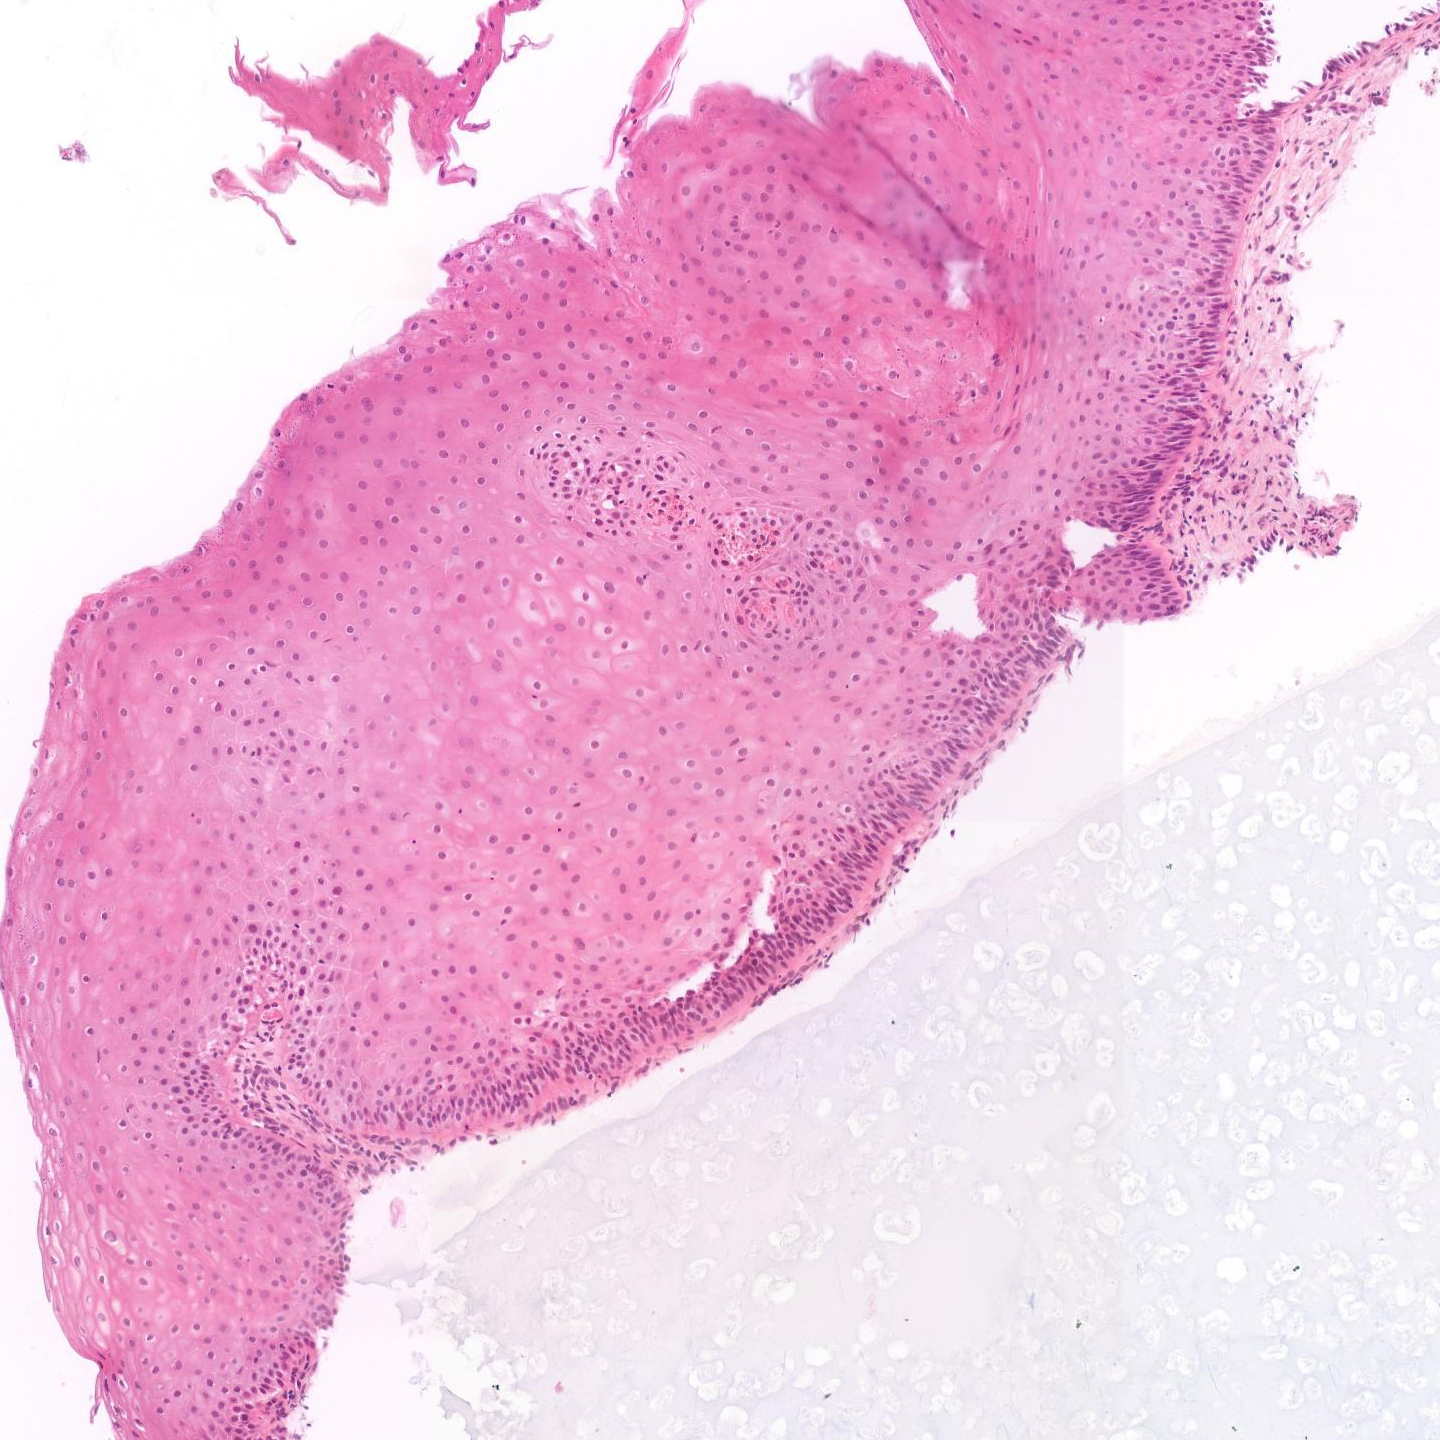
Biopsy of the uterine cervix.
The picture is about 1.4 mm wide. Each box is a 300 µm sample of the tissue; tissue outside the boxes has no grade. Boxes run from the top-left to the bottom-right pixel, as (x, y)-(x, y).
Benign (normal or subnormal): (1014, 70)-(1323, 379); (818, 511)-(1127, 820); (446, 862)-(755, 1171)